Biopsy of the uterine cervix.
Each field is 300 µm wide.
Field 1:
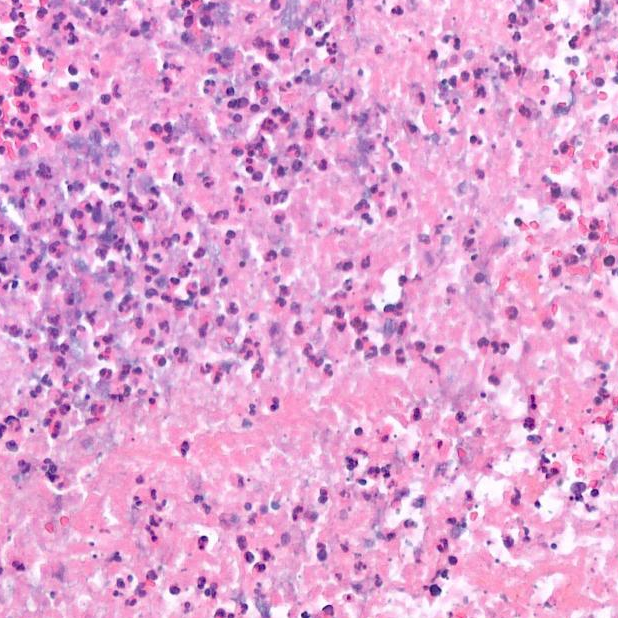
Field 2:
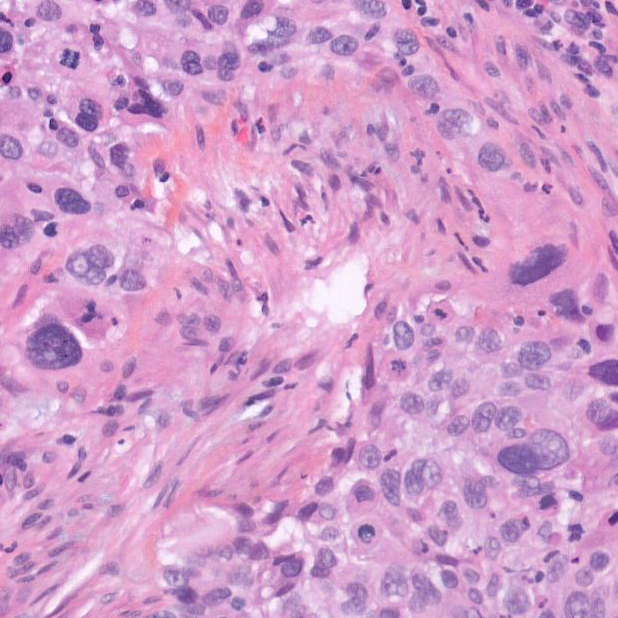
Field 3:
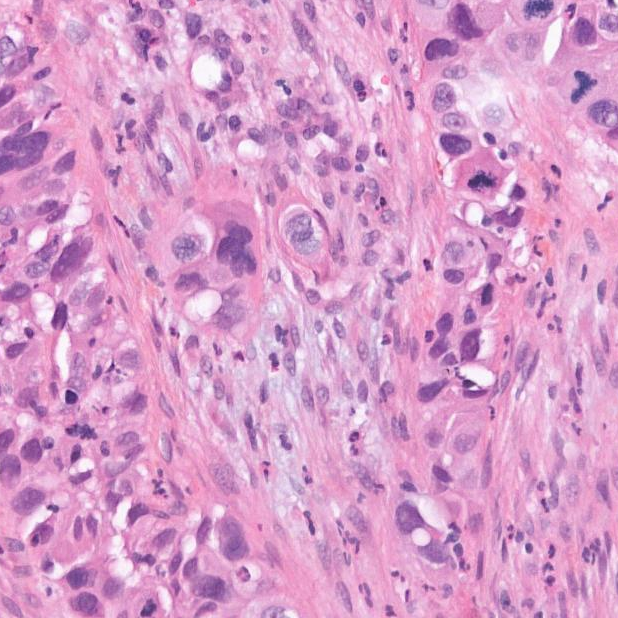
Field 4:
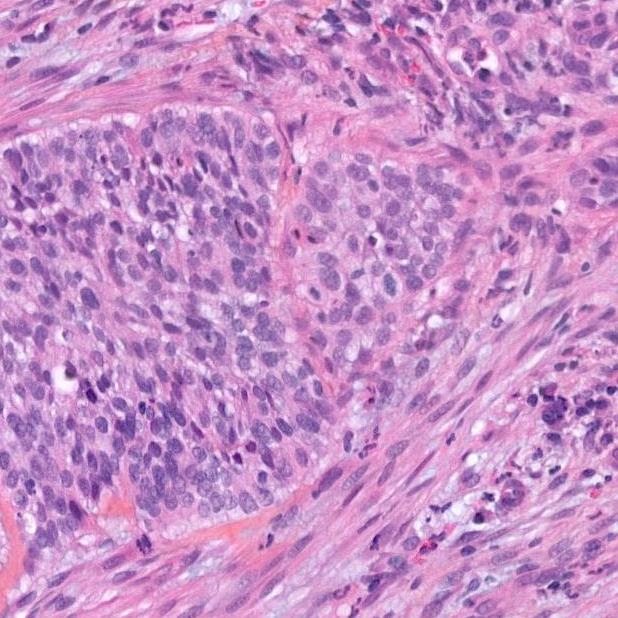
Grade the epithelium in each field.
Field 1: invasive cancer (squamous carcinoma).
Field 2: invasive cancer (squamous carcinoma).
Field 3: invasive cancer (squamous carcinoma).
Field 4: invasive cancer (squamous carcinoma).